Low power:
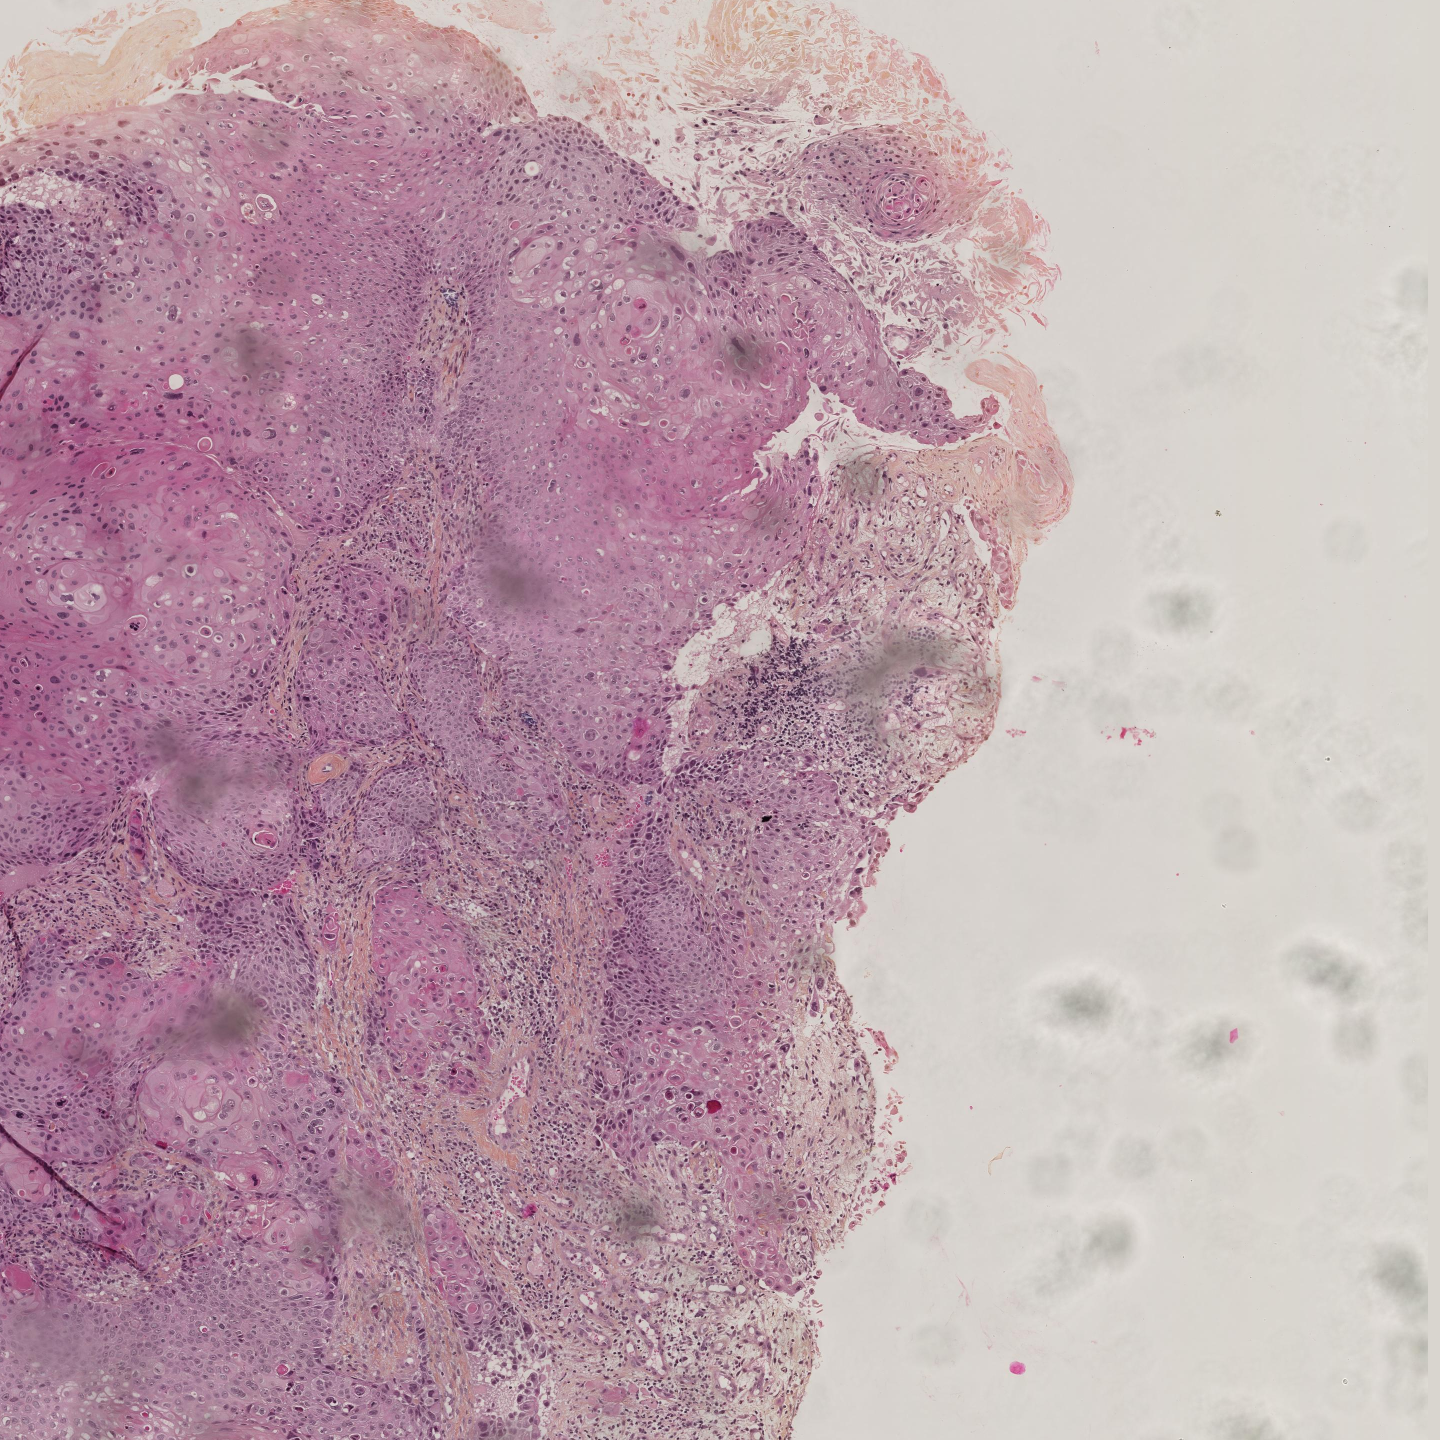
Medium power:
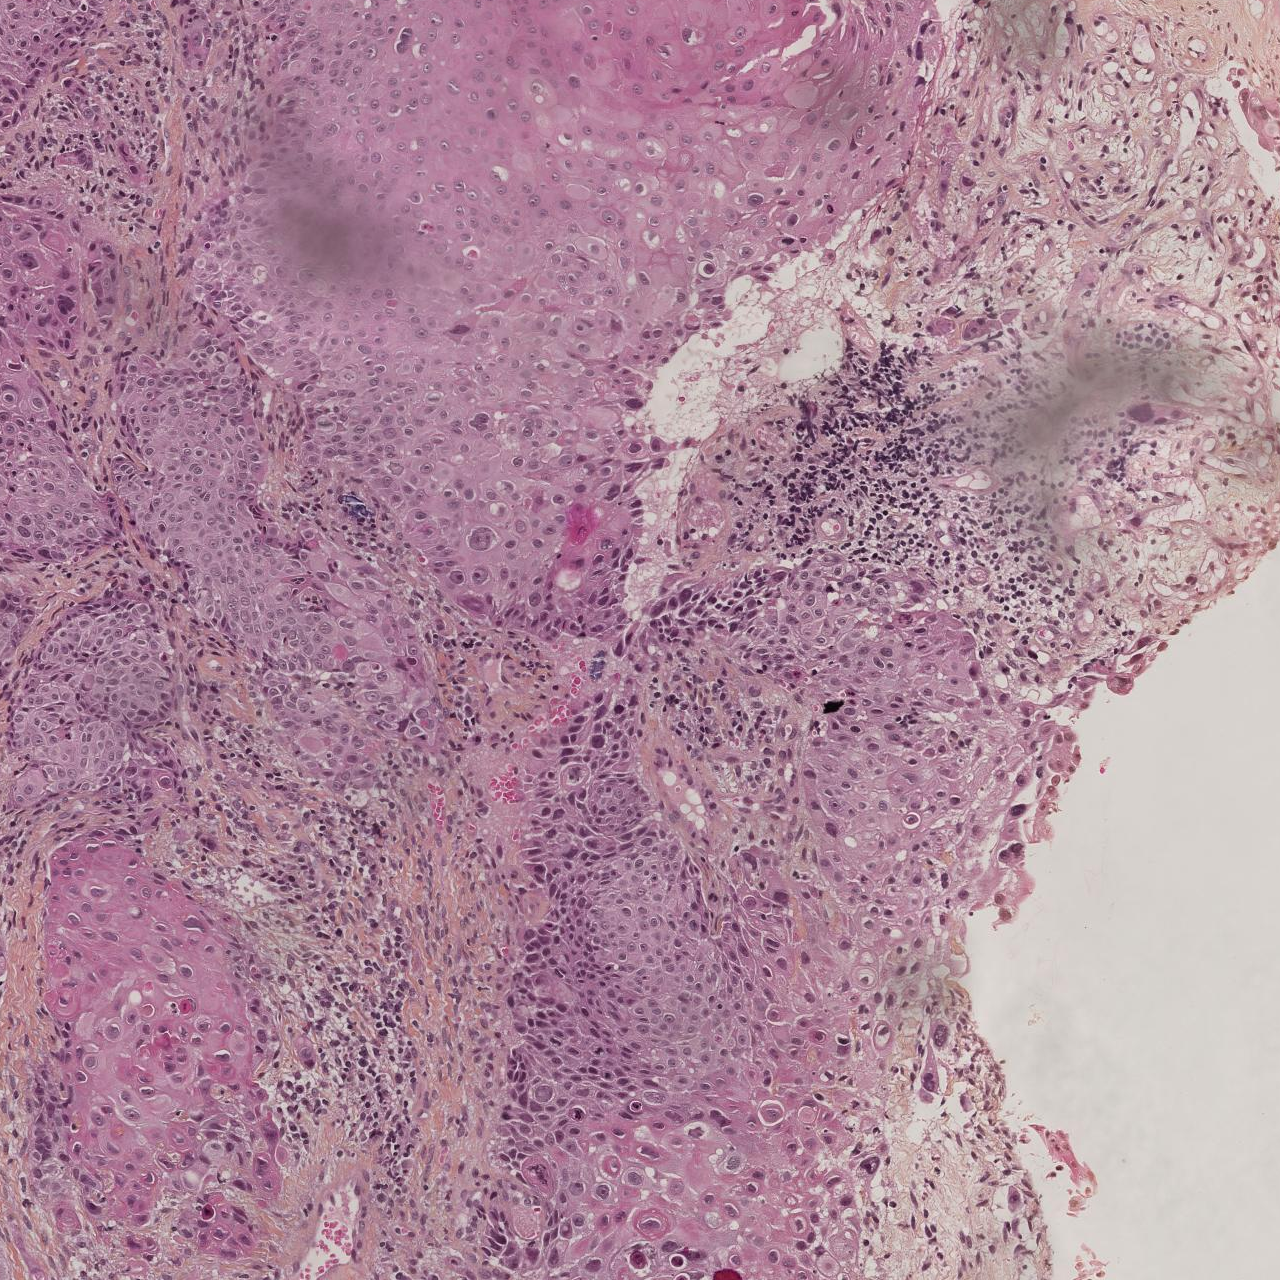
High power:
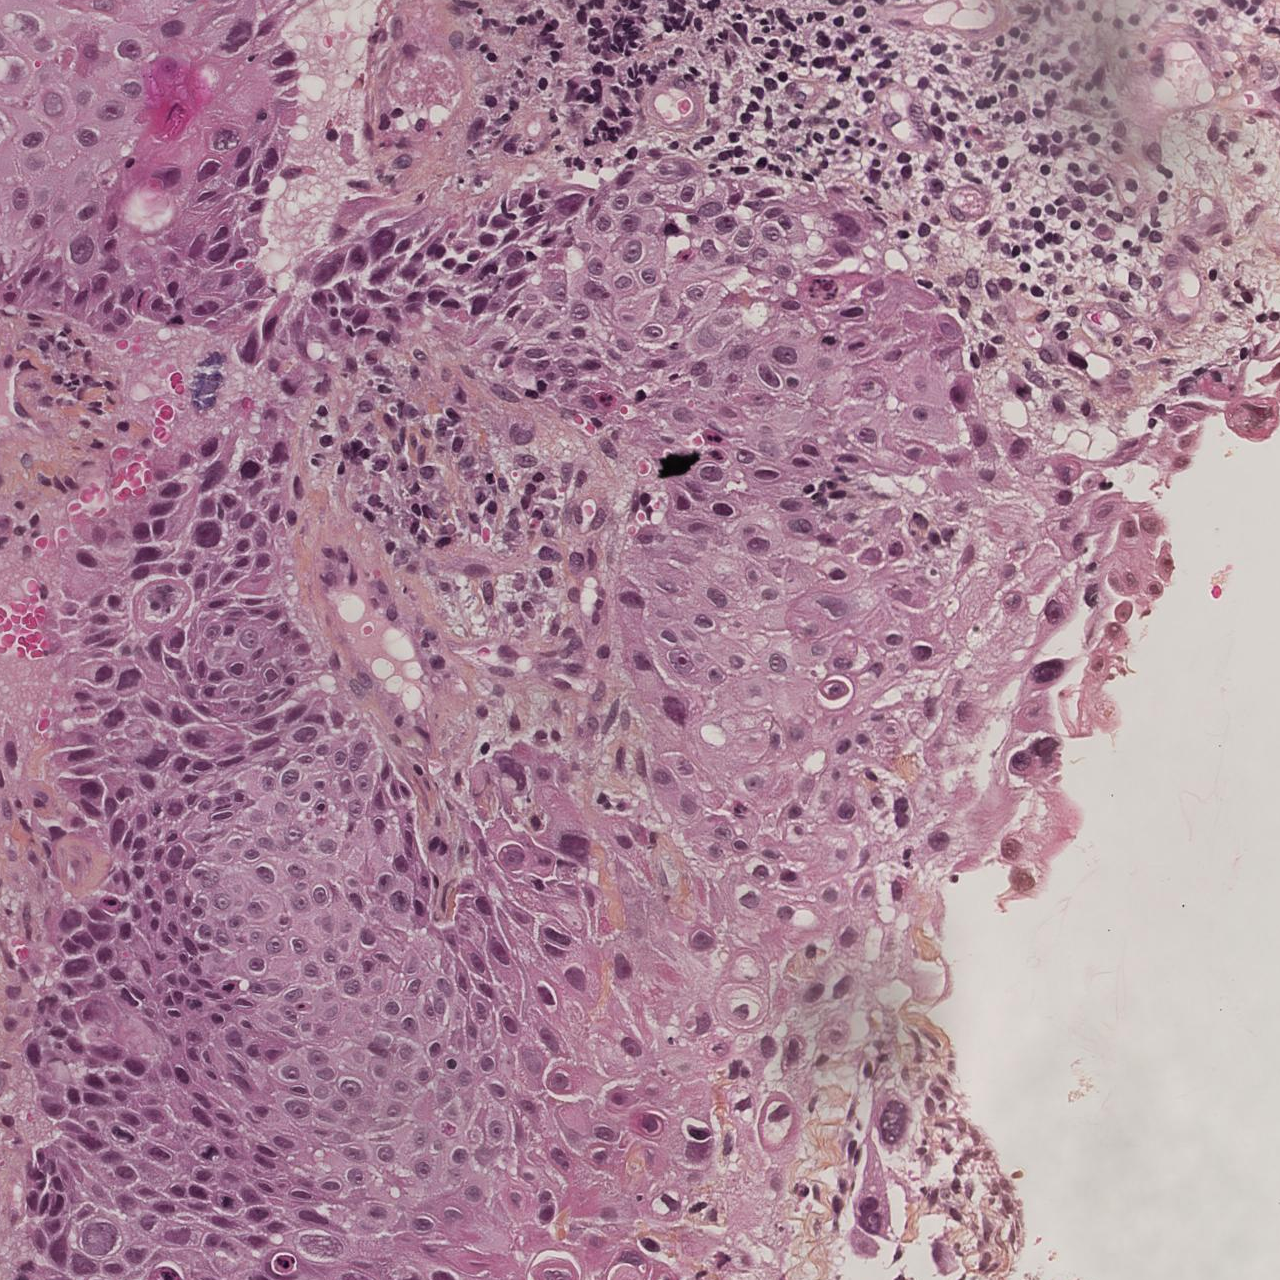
Cervical biopsy.
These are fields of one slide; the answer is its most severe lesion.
Slide grade: invasive squamous carcinoma.